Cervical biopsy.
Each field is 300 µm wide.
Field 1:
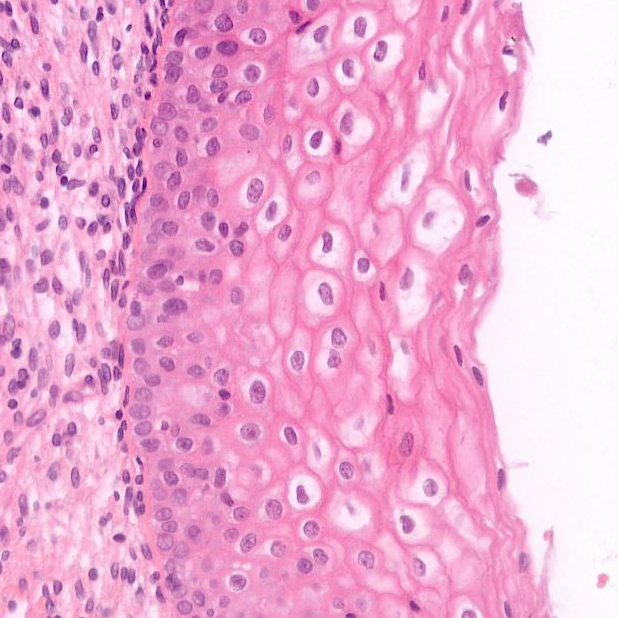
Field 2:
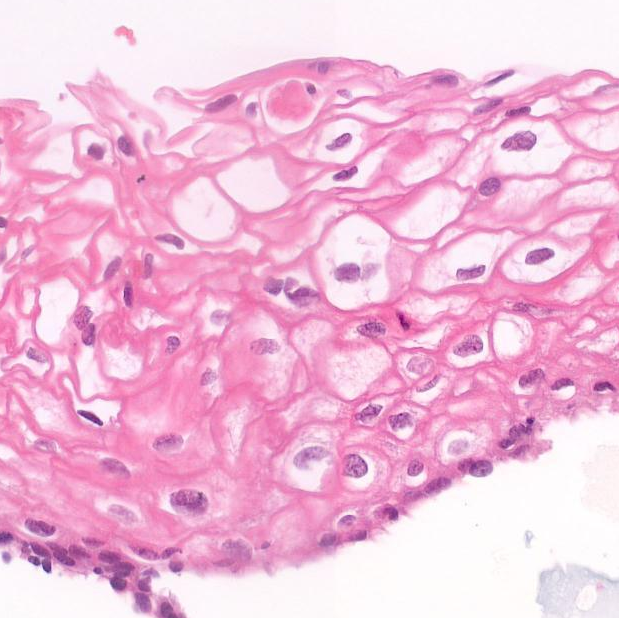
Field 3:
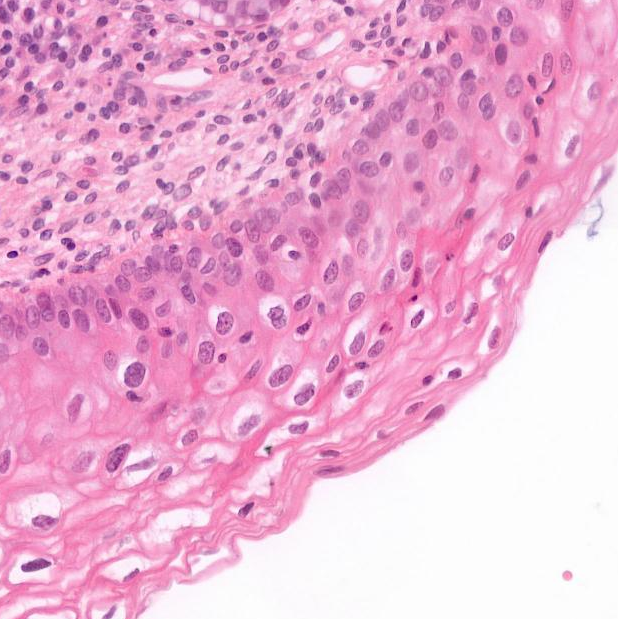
Field 1: low-grade squamous intraepithelial lesion.
Field 2: low-grade squamous intraepithelial lesion.
Field 3: low-grade squamous intraepithelial lesion.